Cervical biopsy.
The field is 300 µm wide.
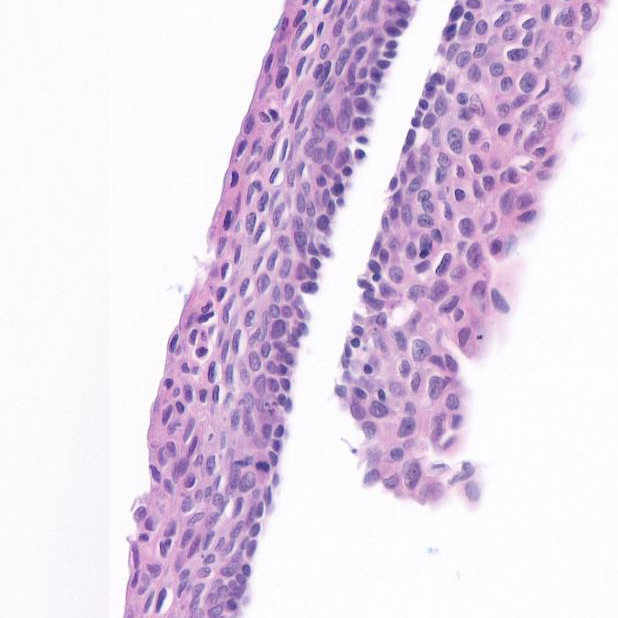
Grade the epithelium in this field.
High-grade squamous intraepithelial lesion.